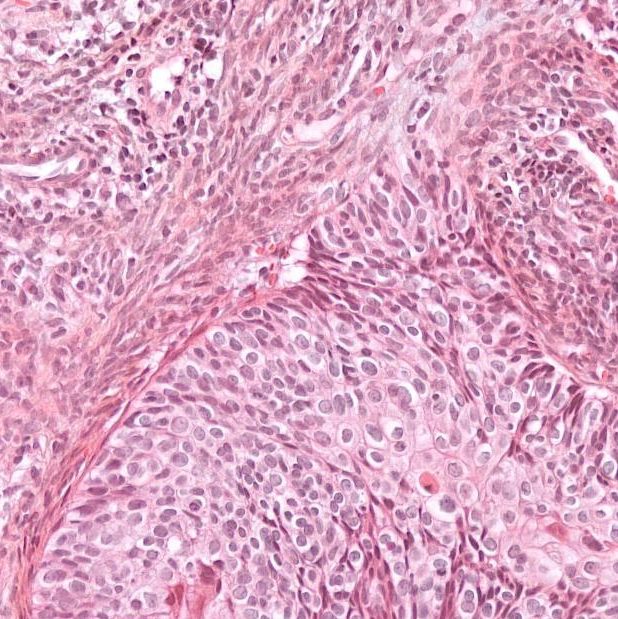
Biopsy of the uterine cervix.
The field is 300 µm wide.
Invasive squamous carcinoma.